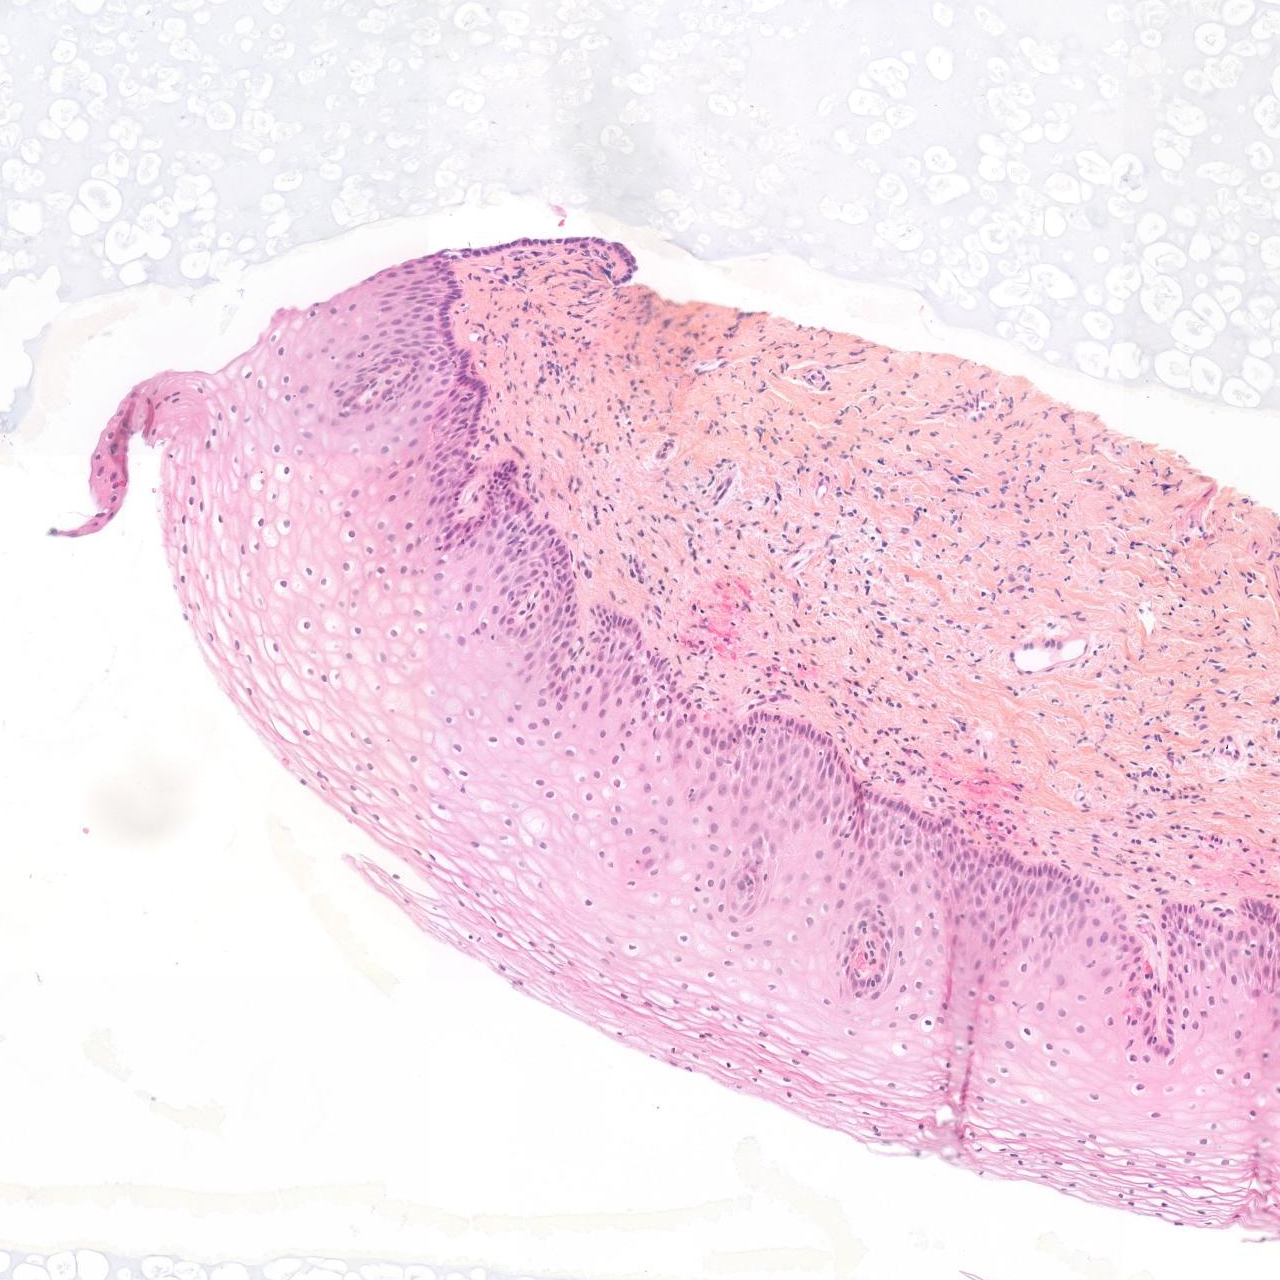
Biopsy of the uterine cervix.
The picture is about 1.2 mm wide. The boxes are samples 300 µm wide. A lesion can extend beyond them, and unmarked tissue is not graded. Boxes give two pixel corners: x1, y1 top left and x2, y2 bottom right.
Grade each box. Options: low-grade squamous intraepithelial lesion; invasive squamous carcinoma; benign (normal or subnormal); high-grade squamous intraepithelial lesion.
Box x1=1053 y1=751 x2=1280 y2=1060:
Benign (normal or subnormal).
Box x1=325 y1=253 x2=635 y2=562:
Benign (normal or subnormal).
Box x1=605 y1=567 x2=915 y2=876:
Benign (normal or subnormal).